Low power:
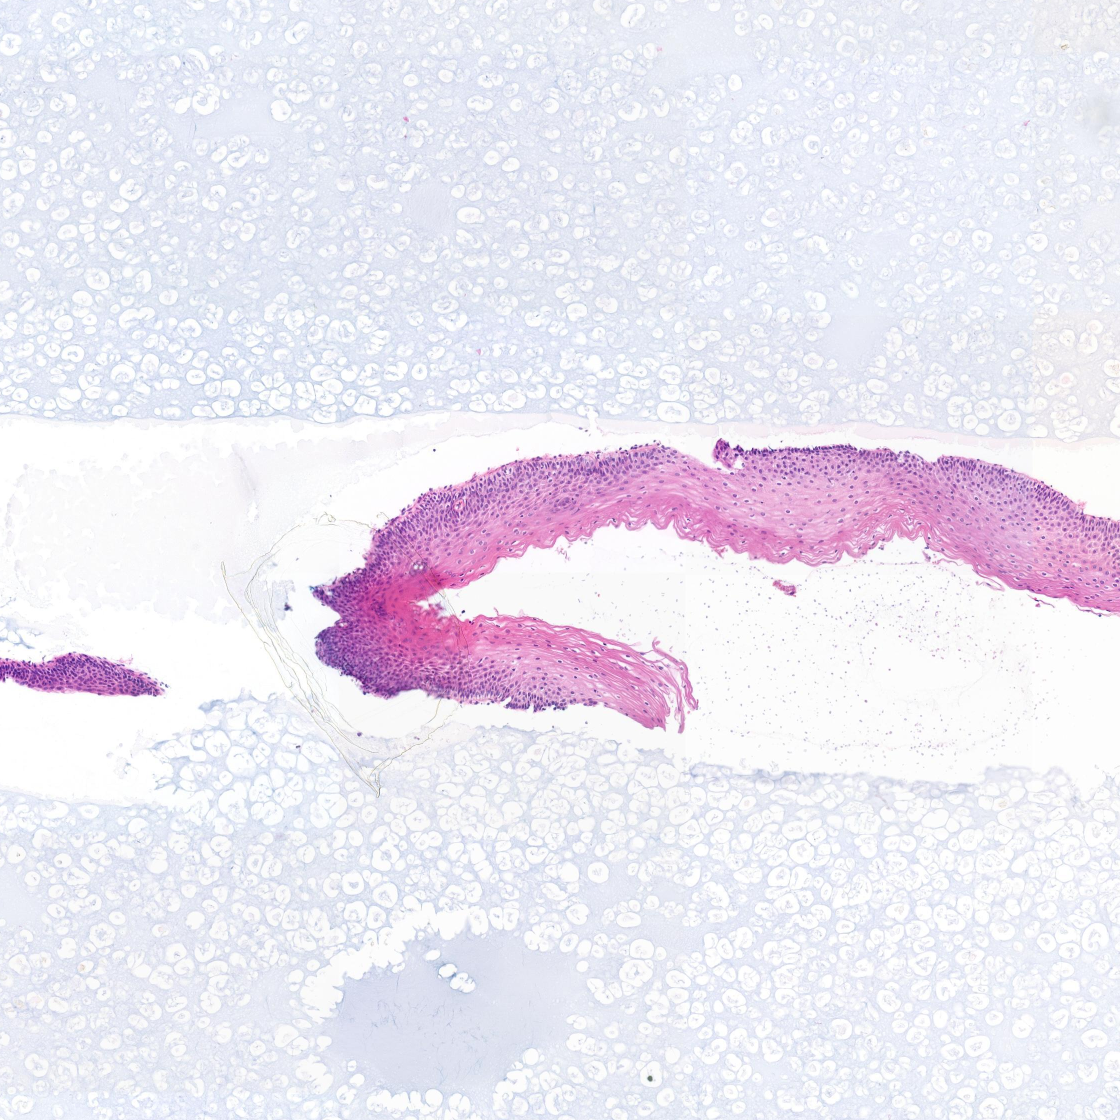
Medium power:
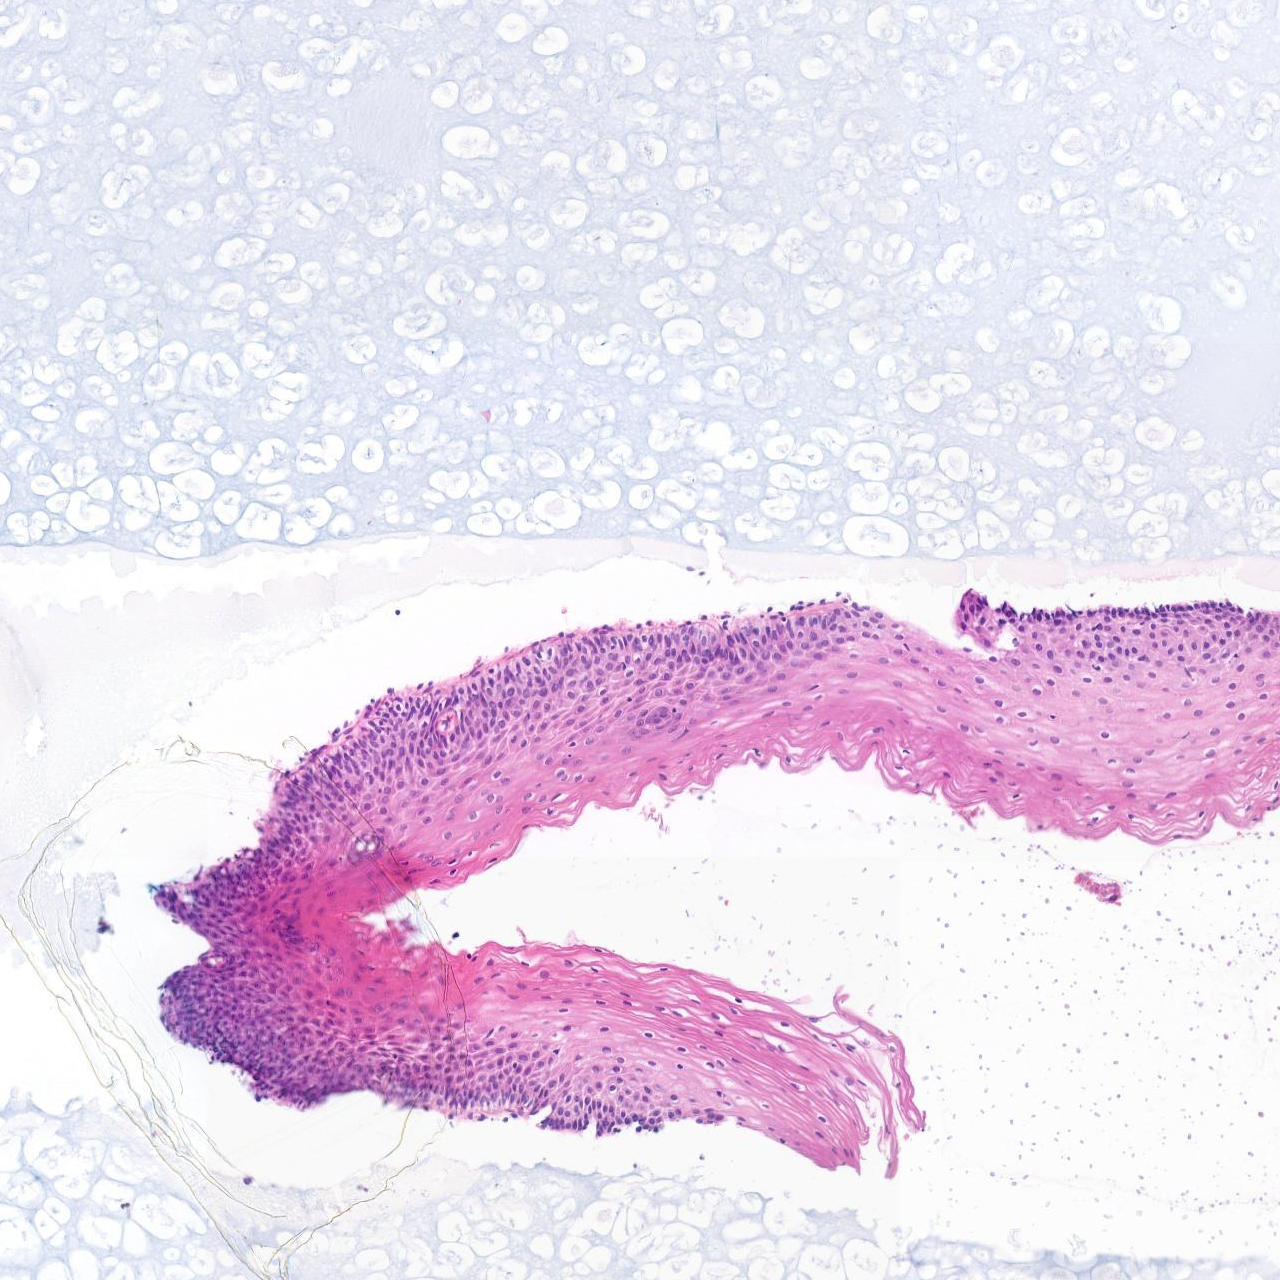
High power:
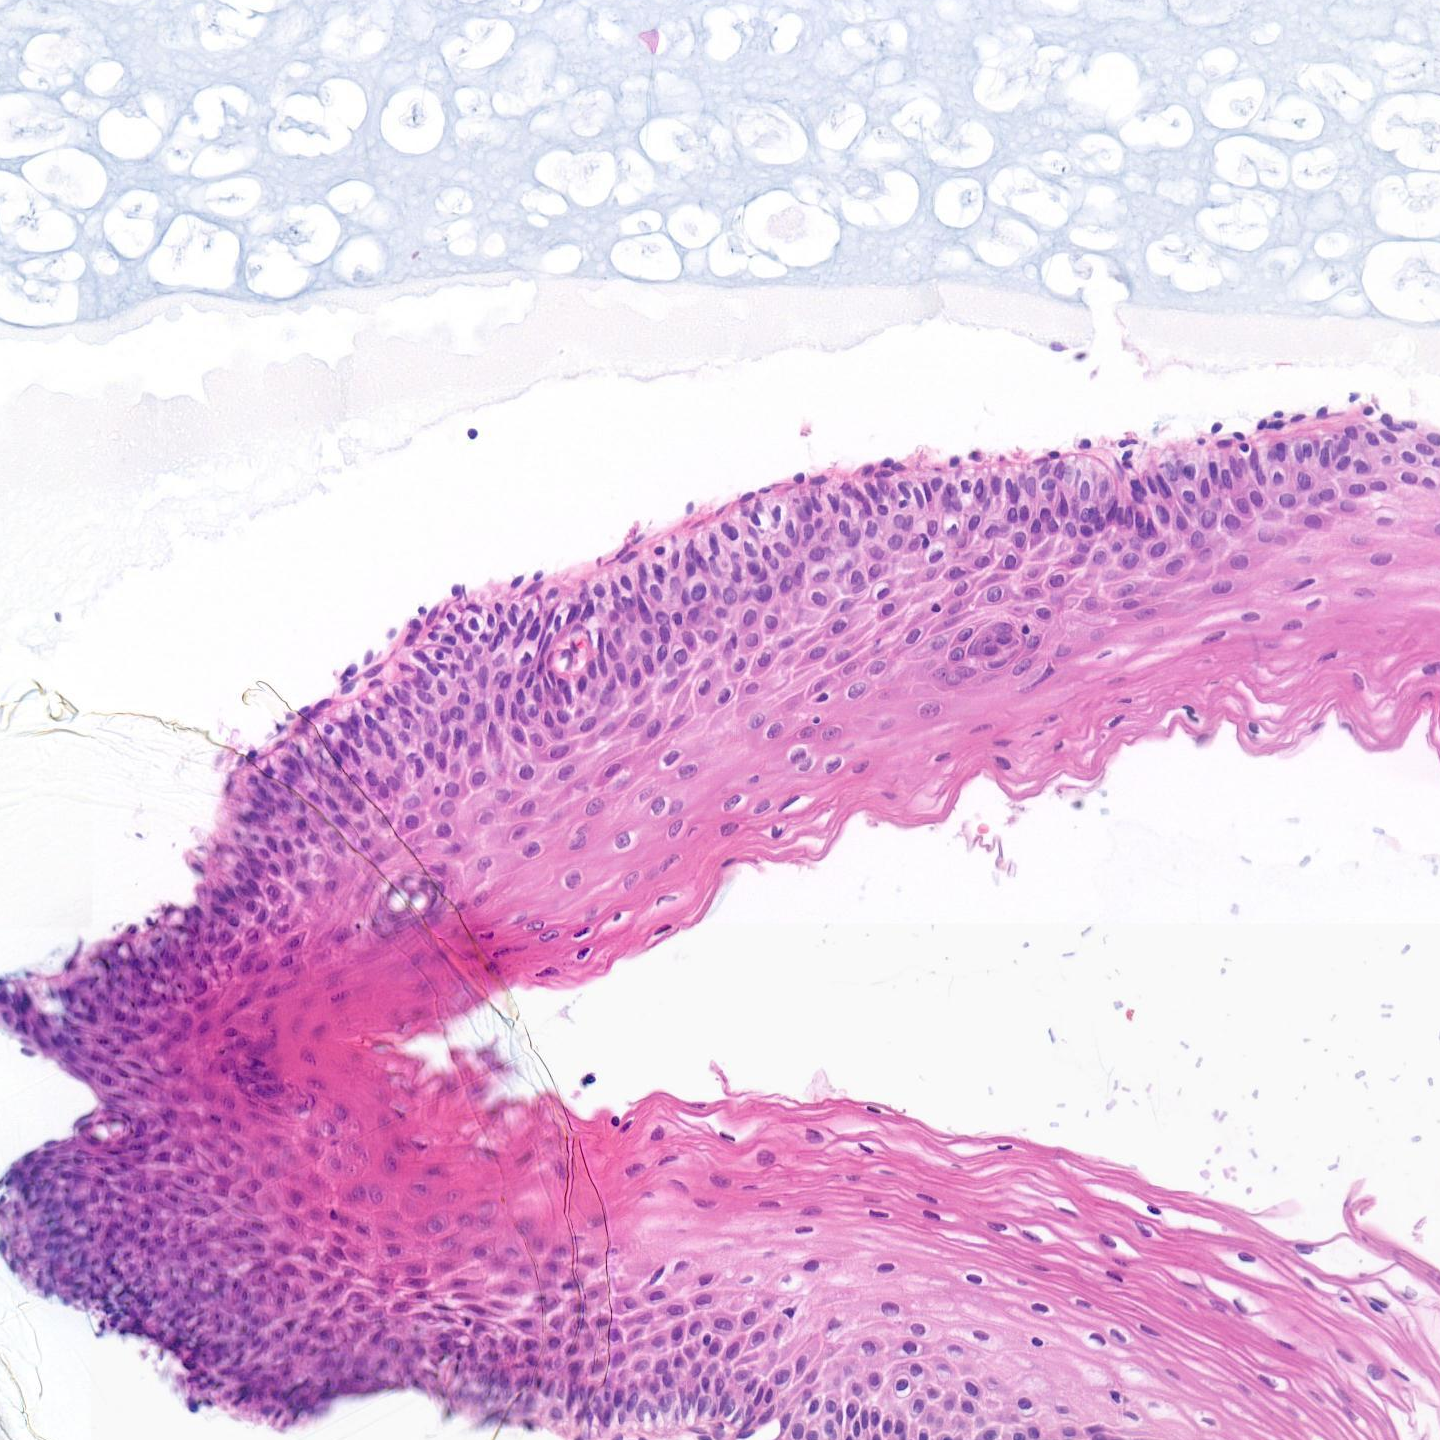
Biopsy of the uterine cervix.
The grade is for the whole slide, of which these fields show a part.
Slide grade: benign.